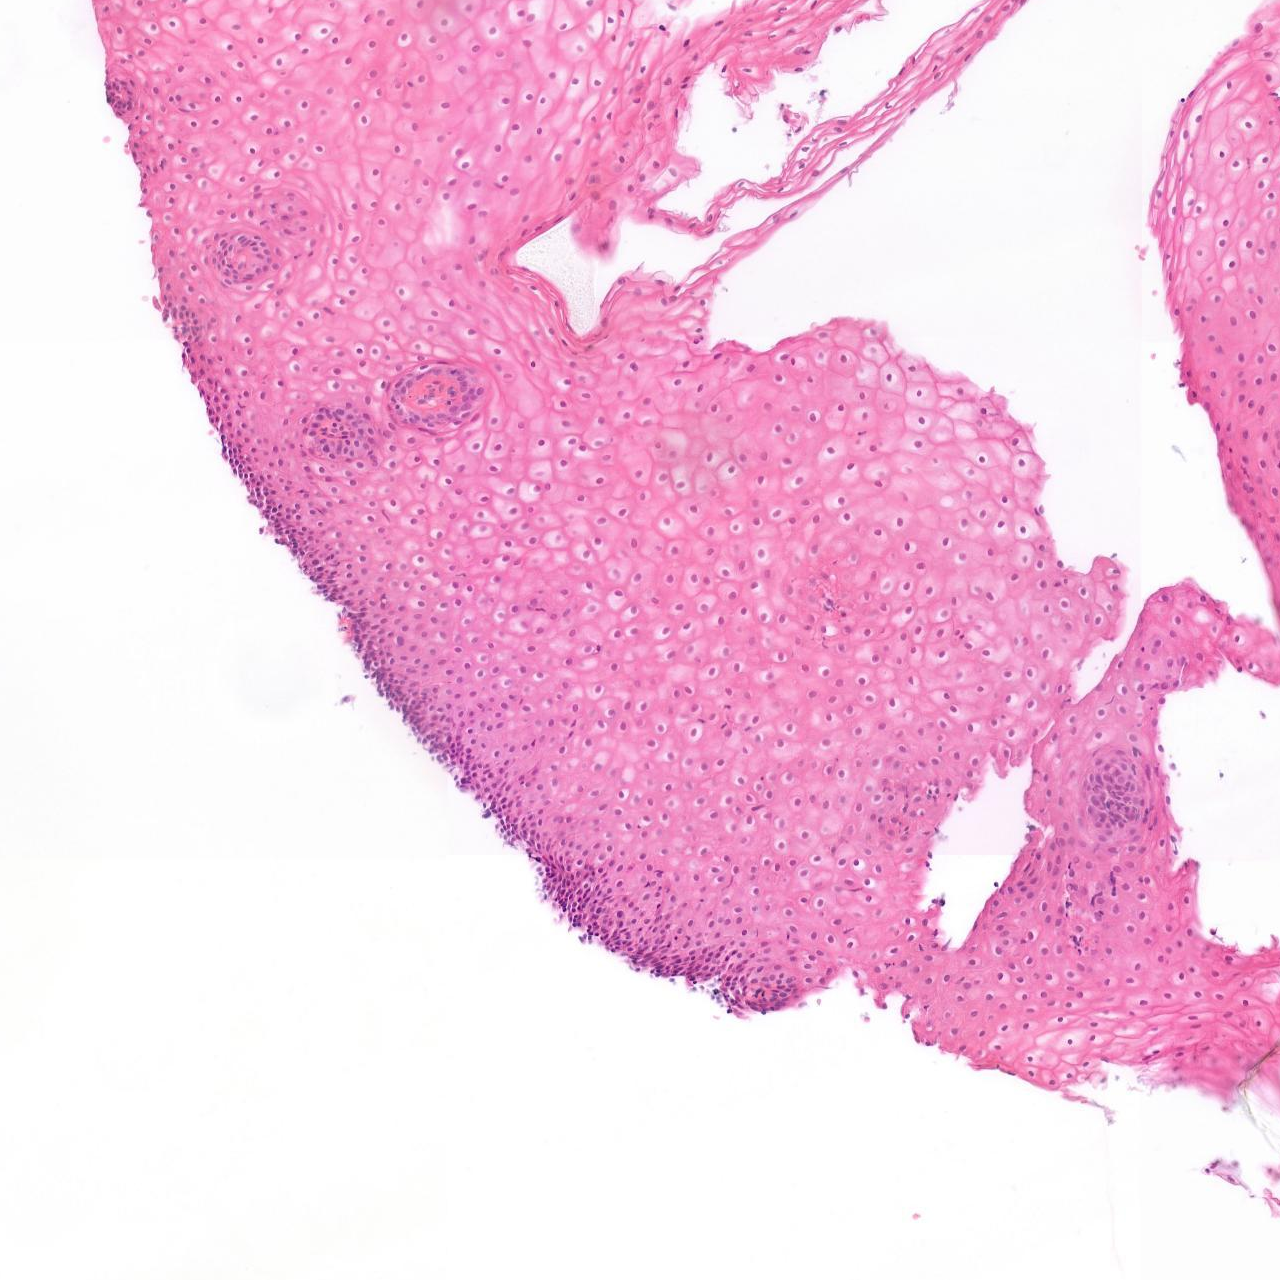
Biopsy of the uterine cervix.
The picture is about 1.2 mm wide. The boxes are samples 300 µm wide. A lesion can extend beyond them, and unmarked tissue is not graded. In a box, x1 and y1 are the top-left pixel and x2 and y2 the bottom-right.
Benign: x1=30 y1=176 x2=340 y2=485; x1=230 y1=542 x2=540 y2=851; x1=632 y1=854 x2=942 y2=1163